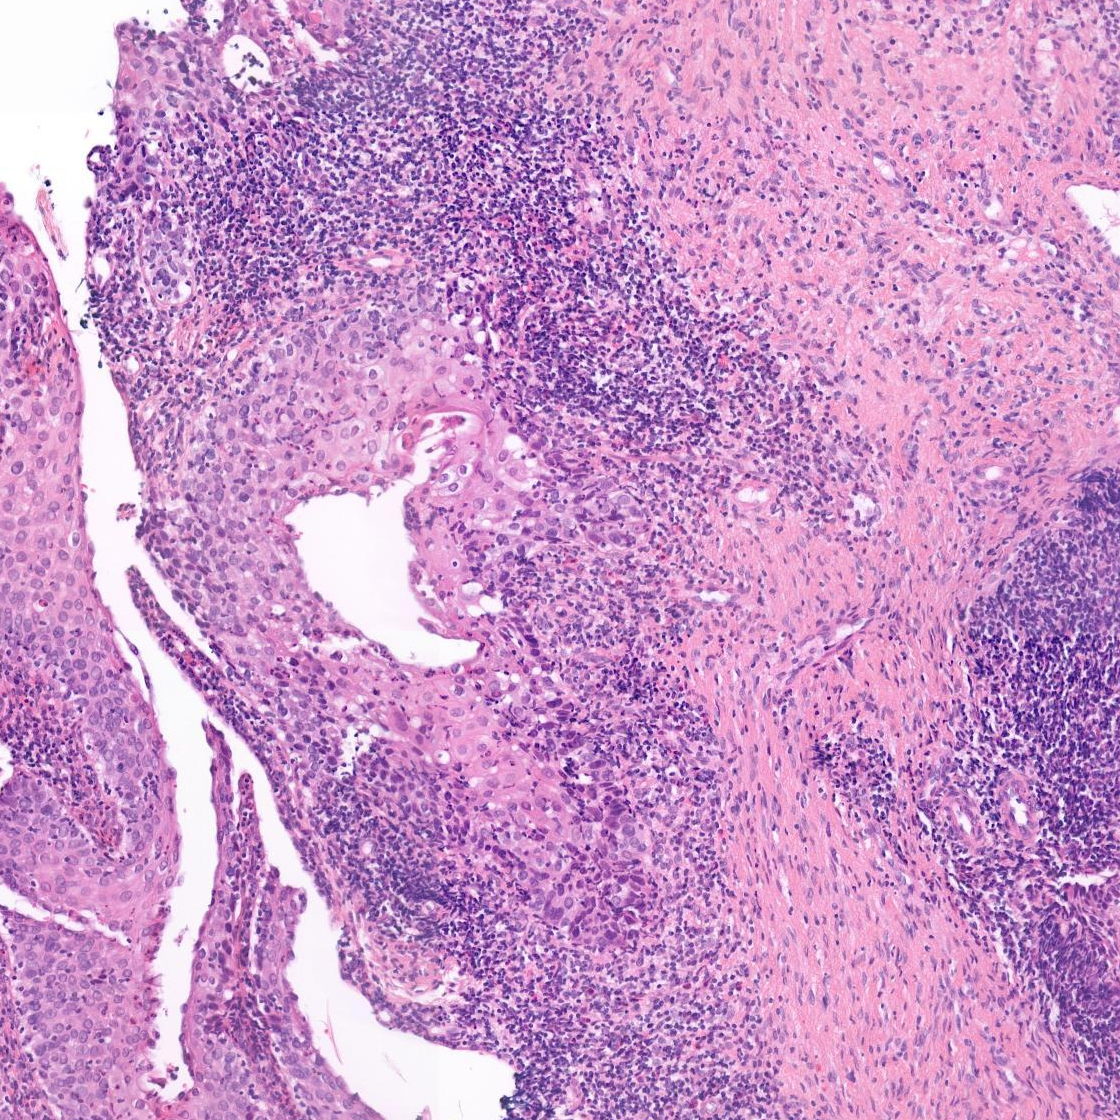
Biopsy of the uterine cervix.
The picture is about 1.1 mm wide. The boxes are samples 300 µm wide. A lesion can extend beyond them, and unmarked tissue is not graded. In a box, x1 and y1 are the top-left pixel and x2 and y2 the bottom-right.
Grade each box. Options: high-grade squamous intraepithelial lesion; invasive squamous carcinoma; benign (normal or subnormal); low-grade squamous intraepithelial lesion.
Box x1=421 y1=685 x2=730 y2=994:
Invasive squamous carcinoma.